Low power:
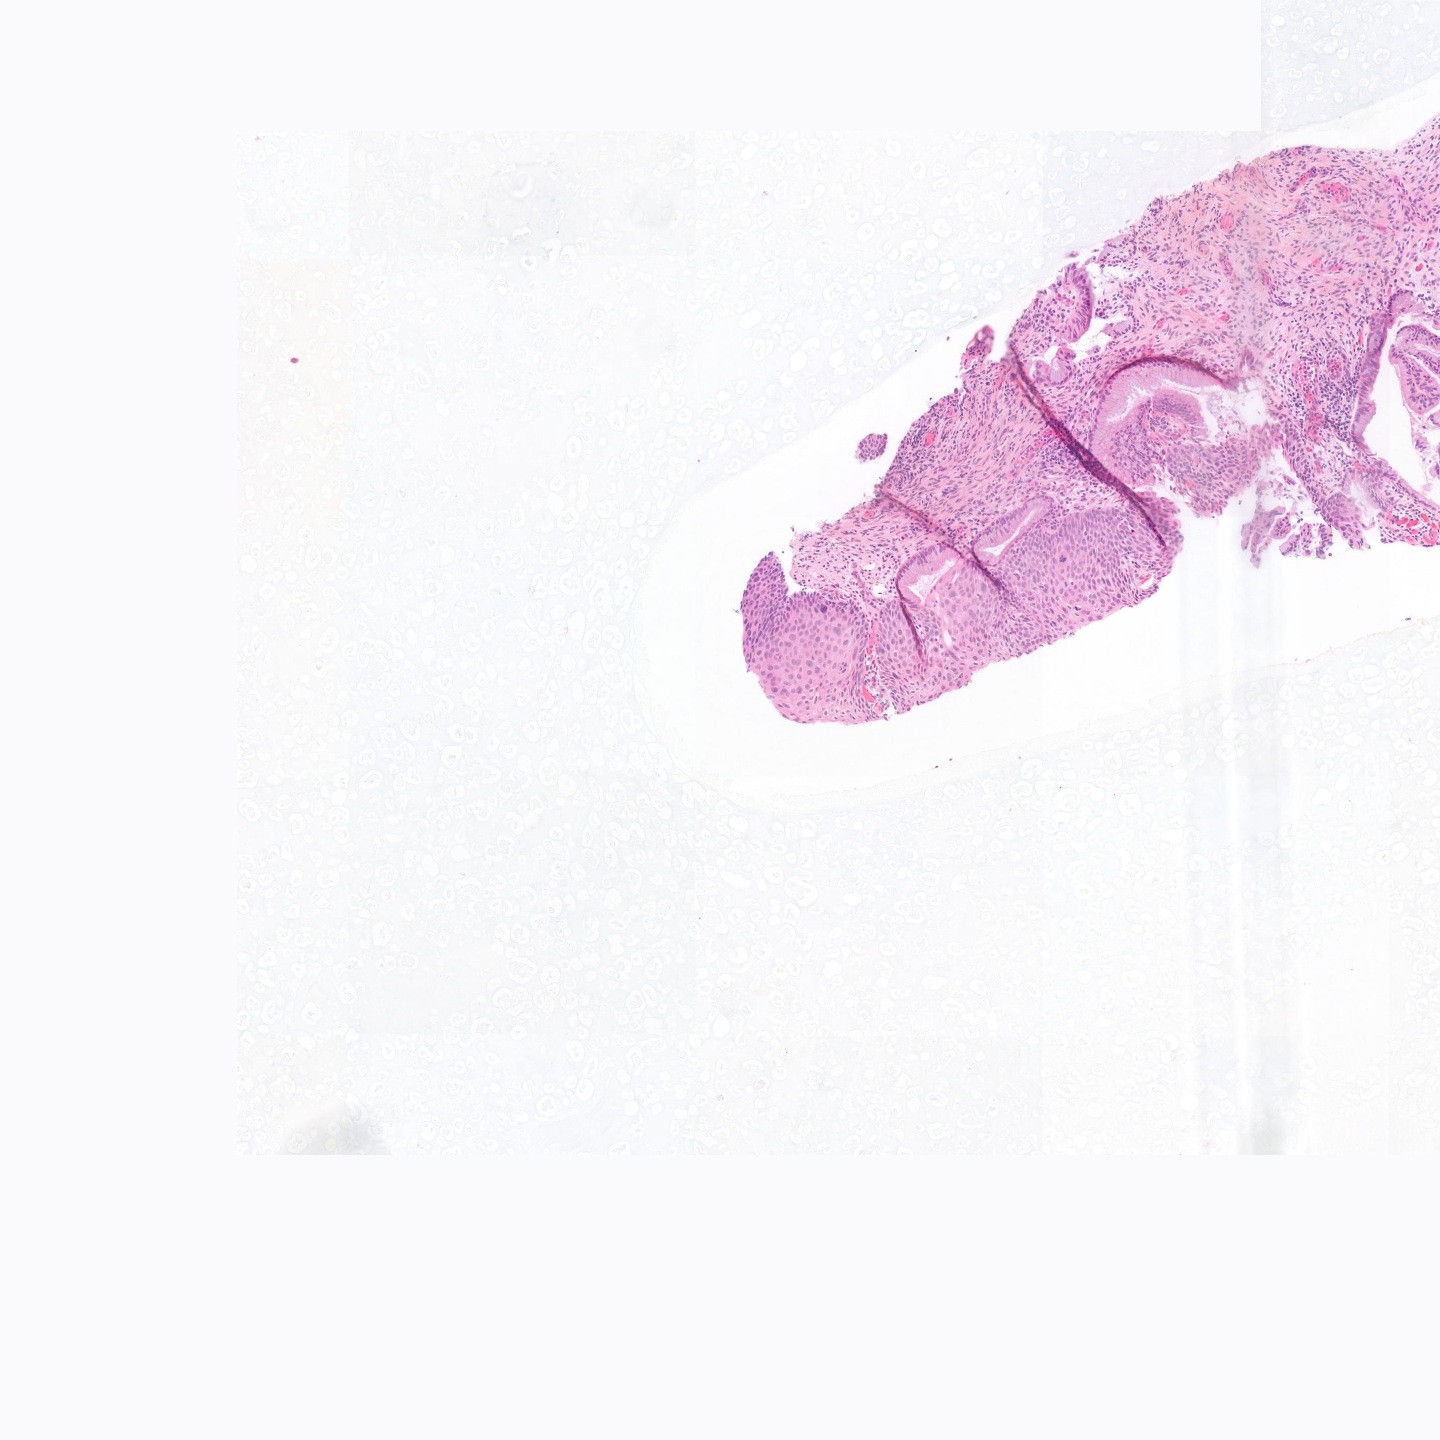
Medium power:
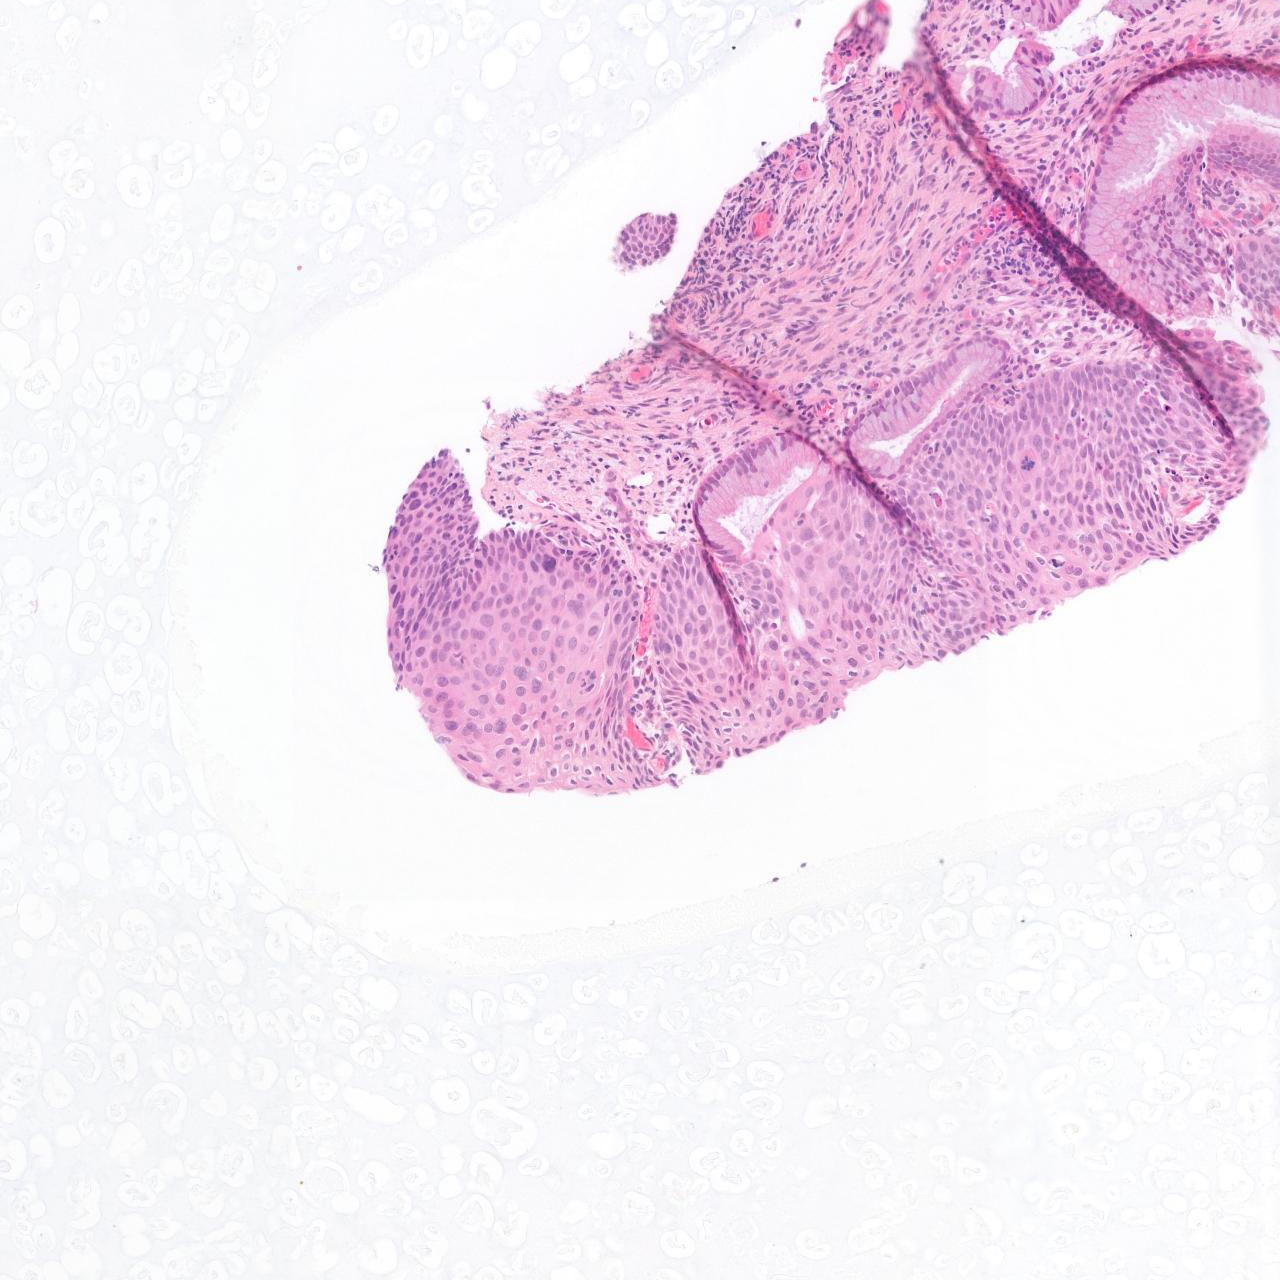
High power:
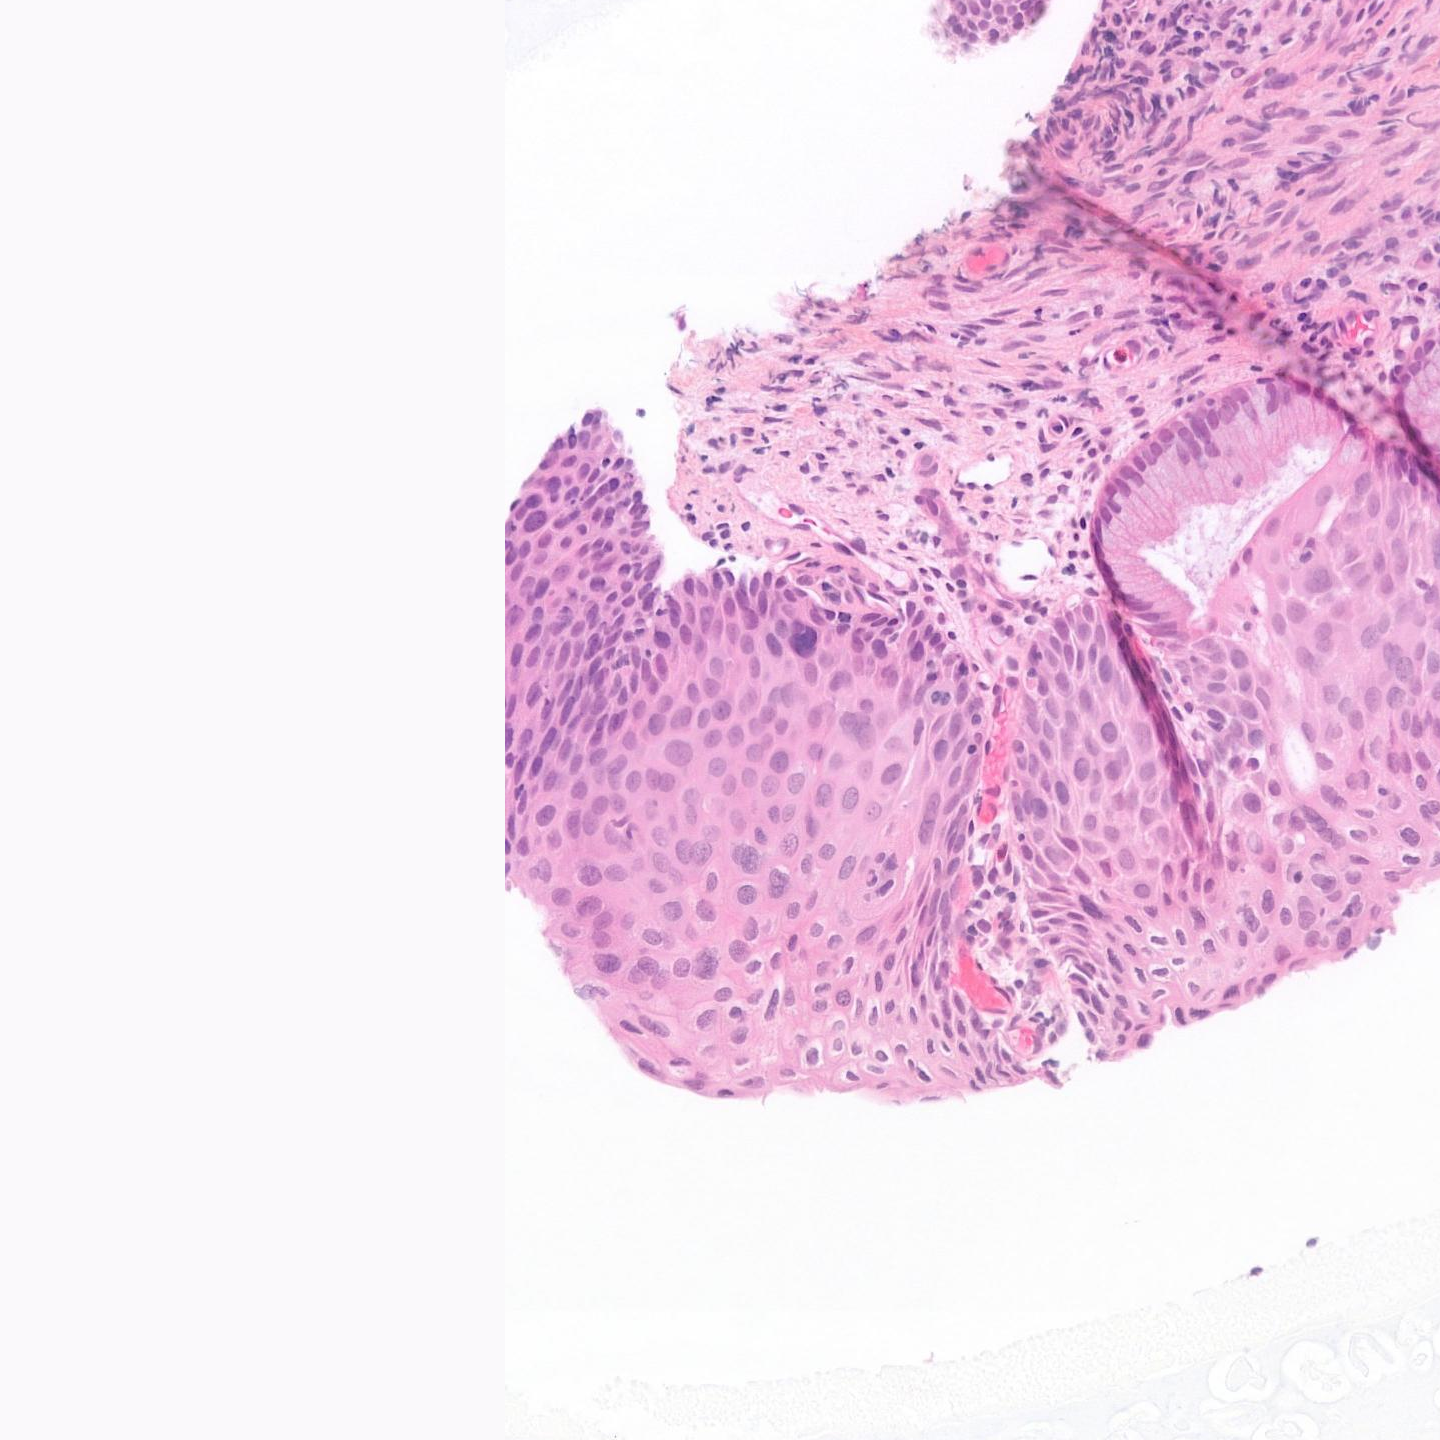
Biopsy of the uterine cervix.
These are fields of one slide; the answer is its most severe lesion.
HSIL (high-grade squamous intraepithelial lesion).